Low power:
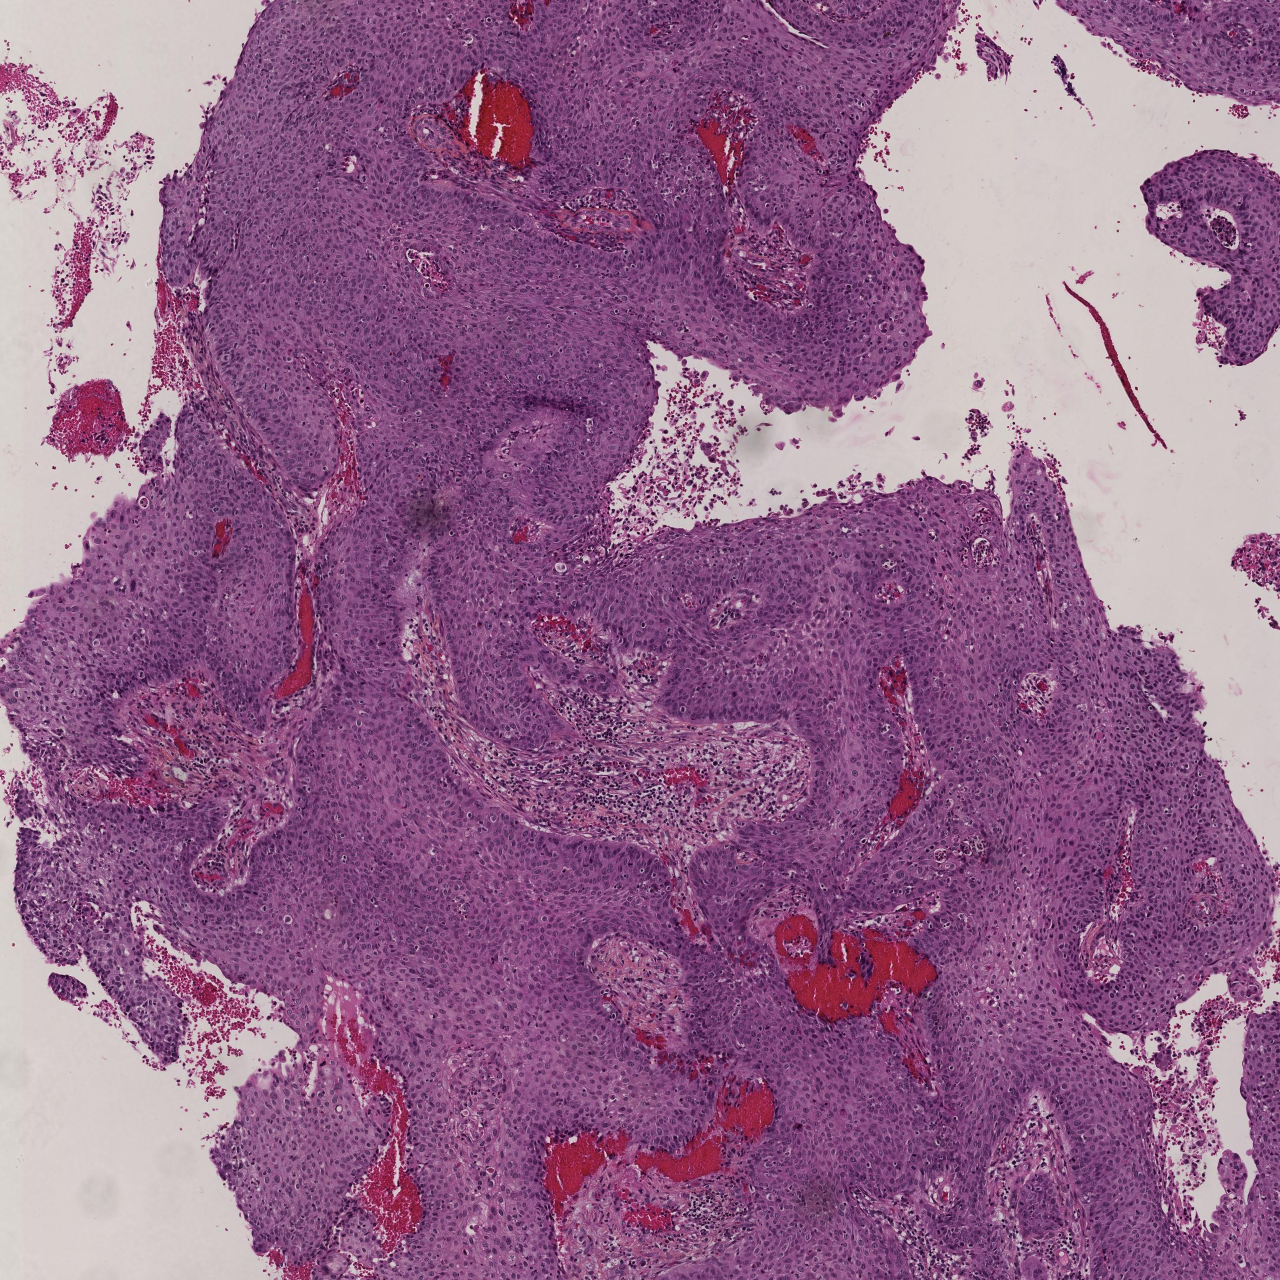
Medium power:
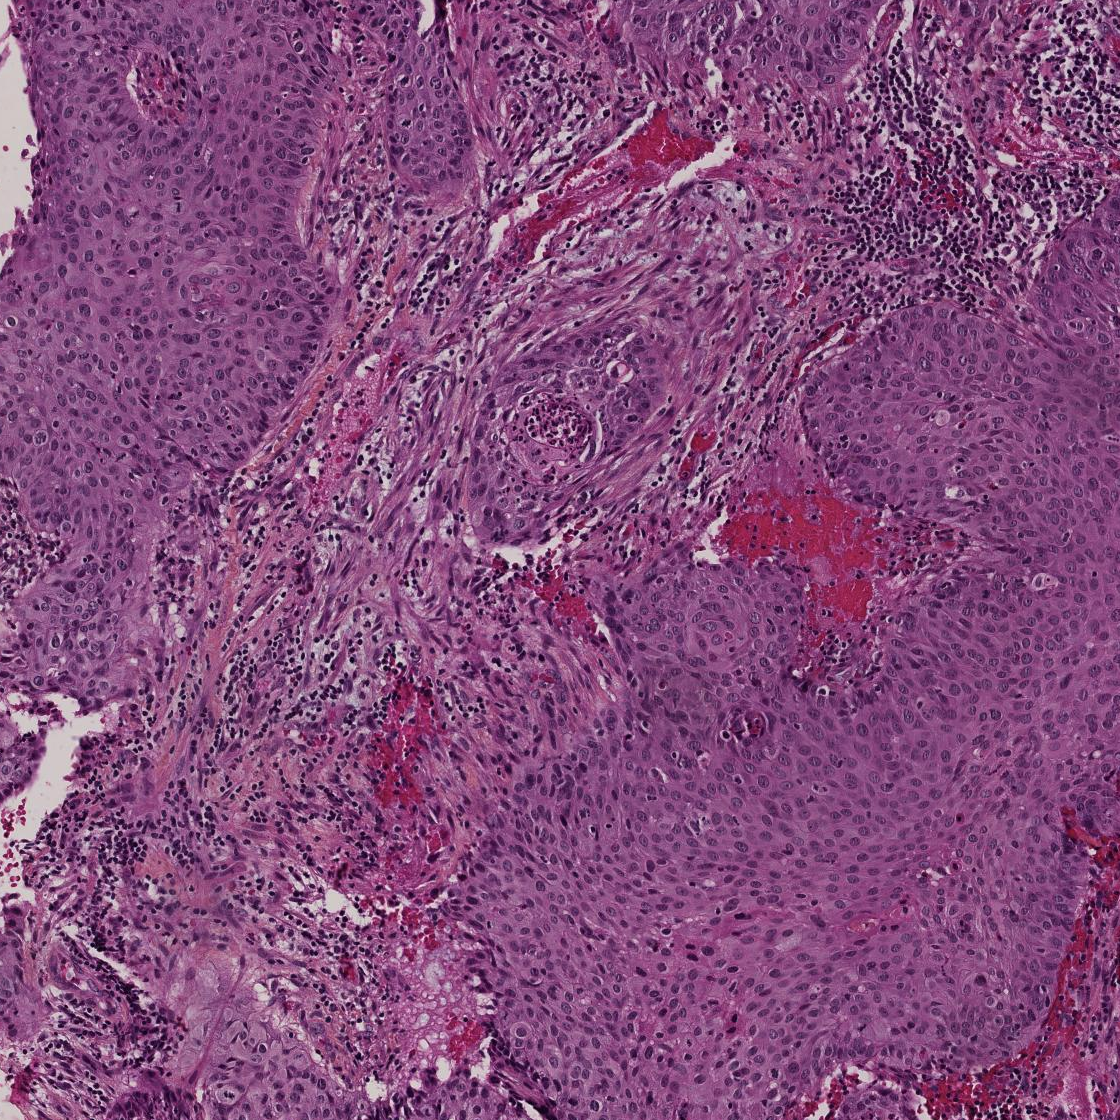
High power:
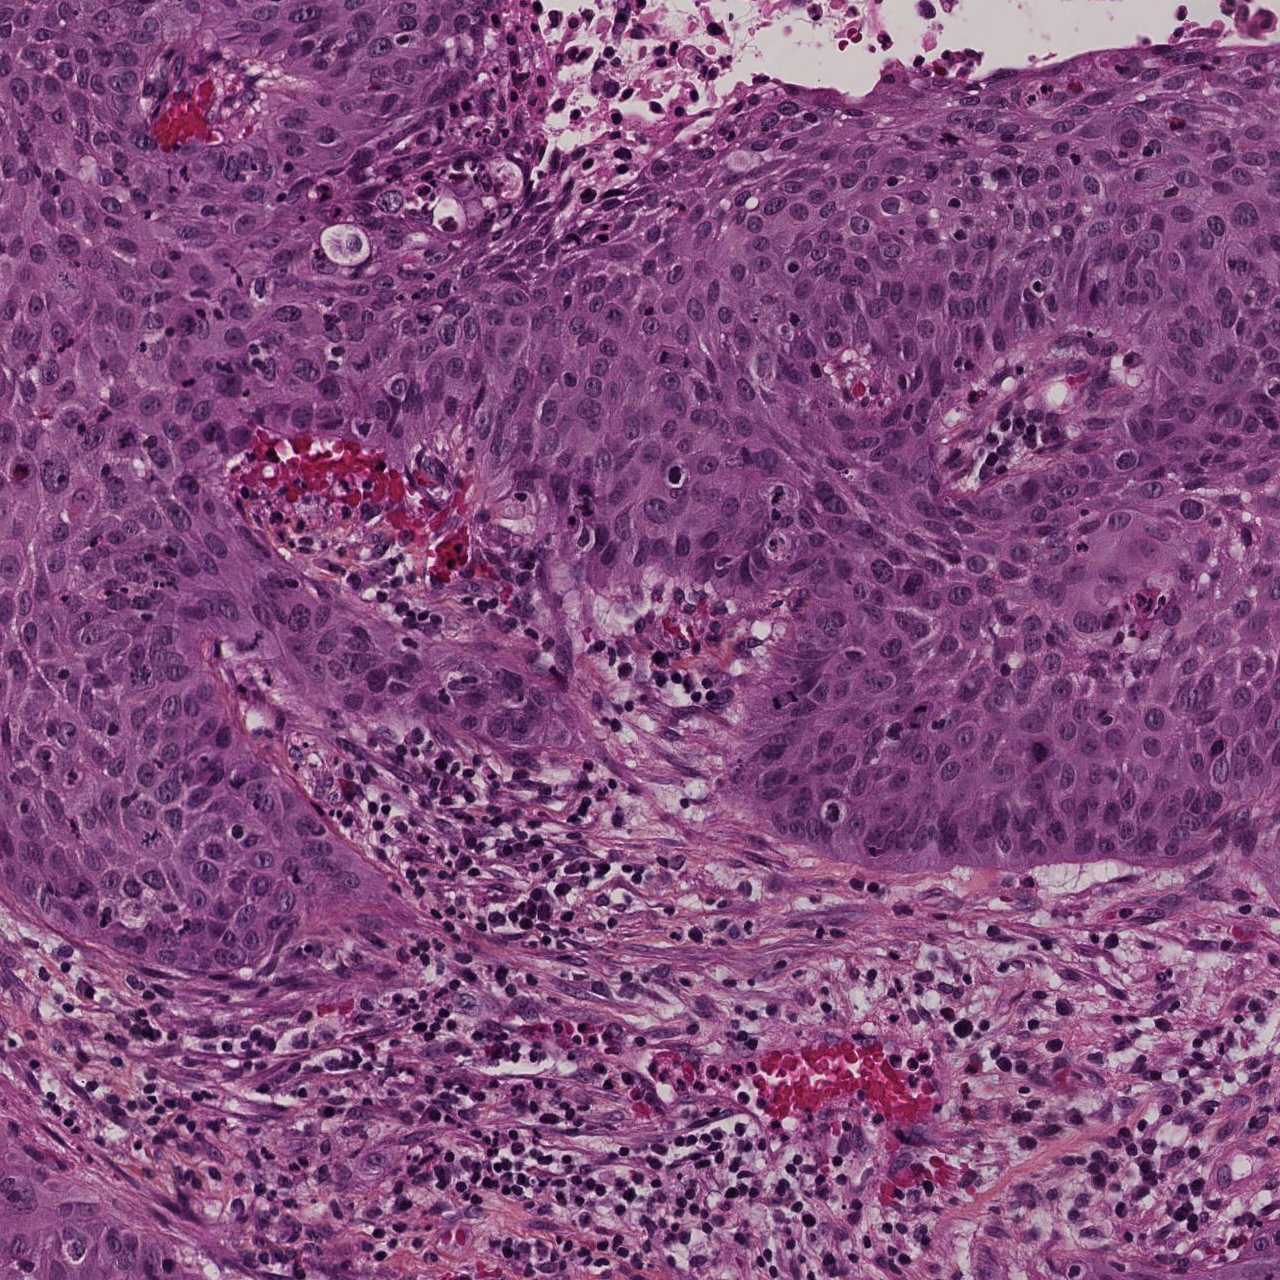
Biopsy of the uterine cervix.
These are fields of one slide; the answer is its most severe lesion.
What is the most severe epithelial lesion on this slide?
Most severe finding on the slide: invasive squamous carcinoma.